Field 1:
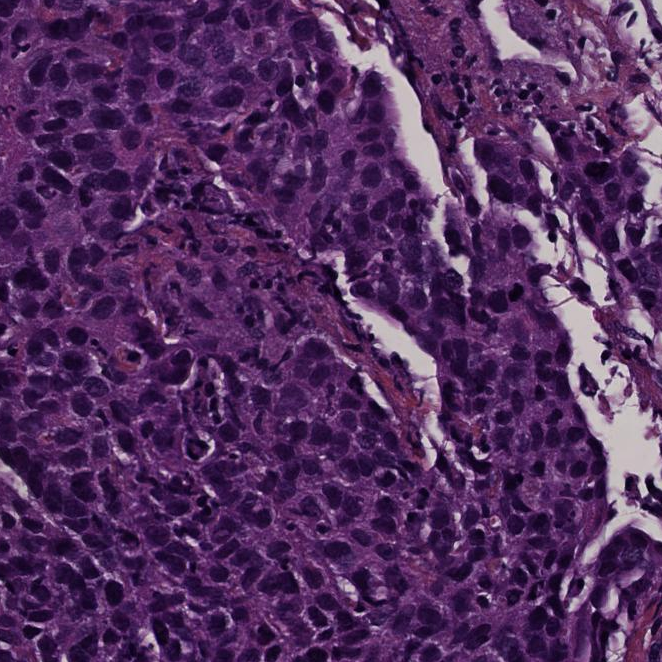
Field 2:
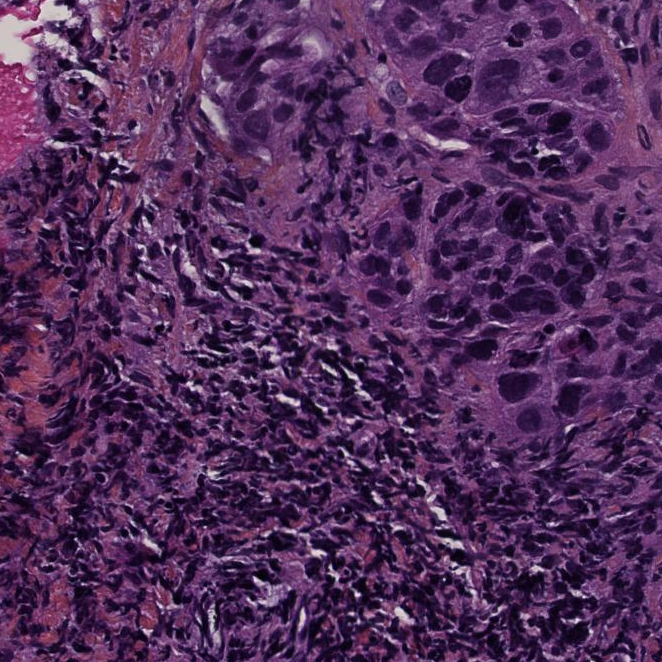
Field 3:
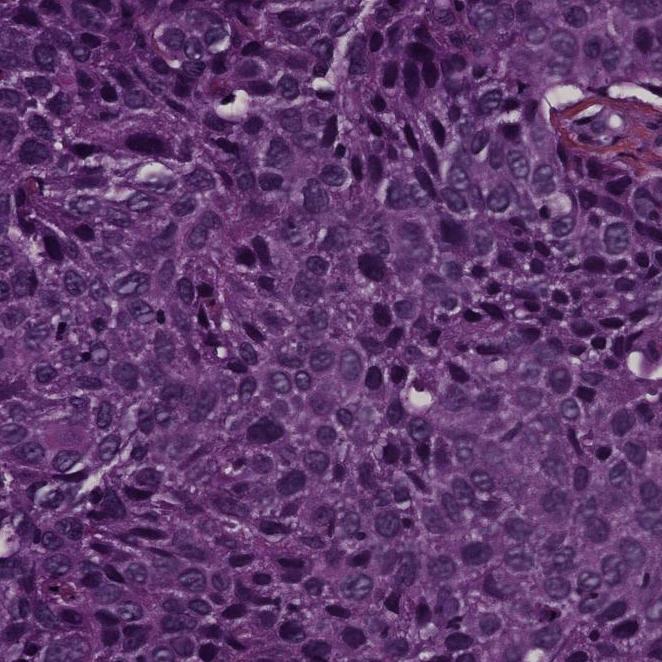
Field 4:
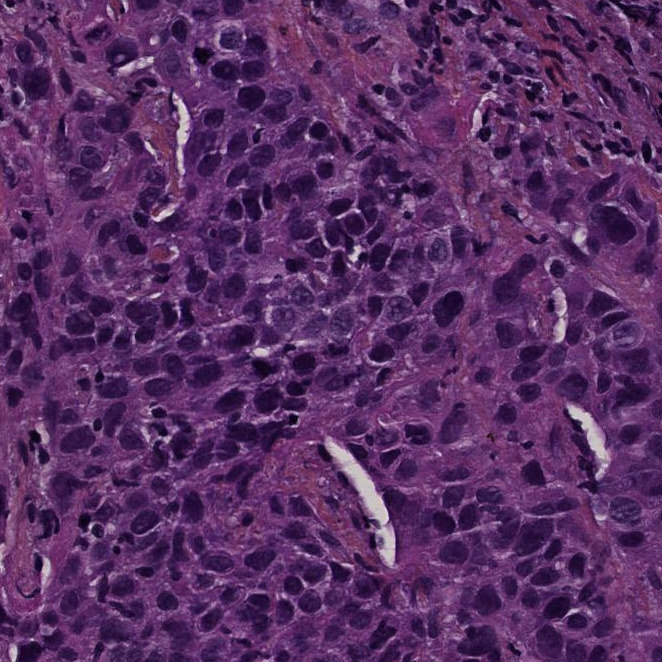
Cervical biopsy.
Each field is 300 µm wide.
Field 1: invasive squamous carcinoma.
Field 2: invasive squamous carcinoma.
Field 3: invasive squamous carcinoma.
Field 4: invasive squamous carcinoma.